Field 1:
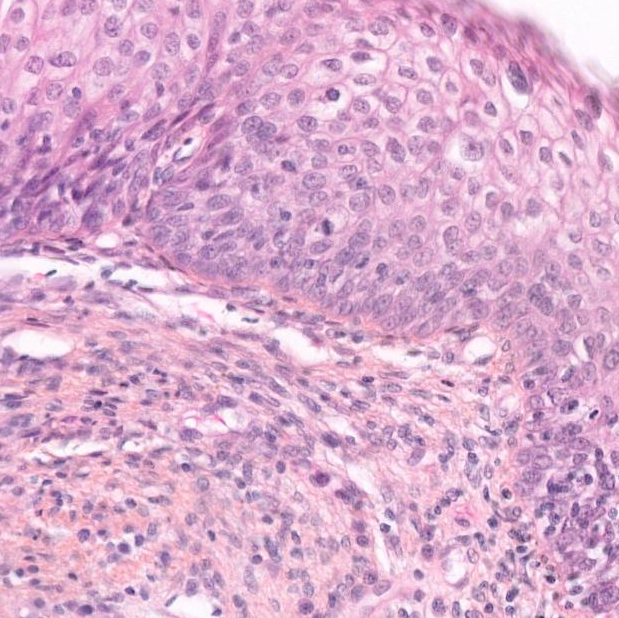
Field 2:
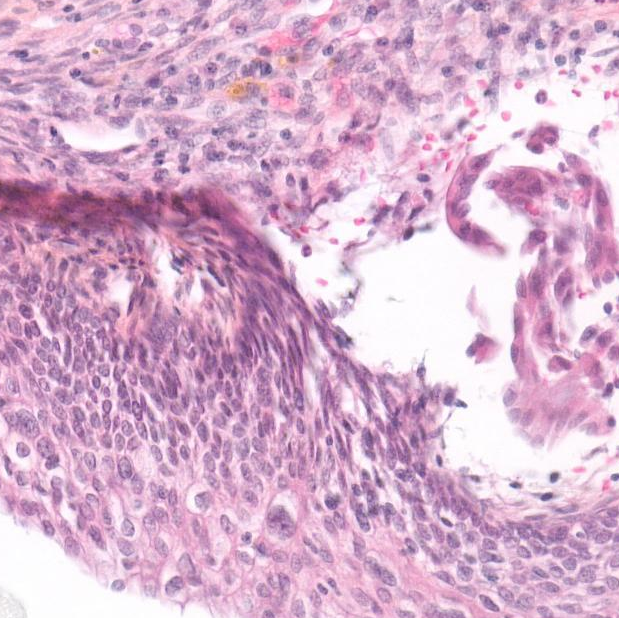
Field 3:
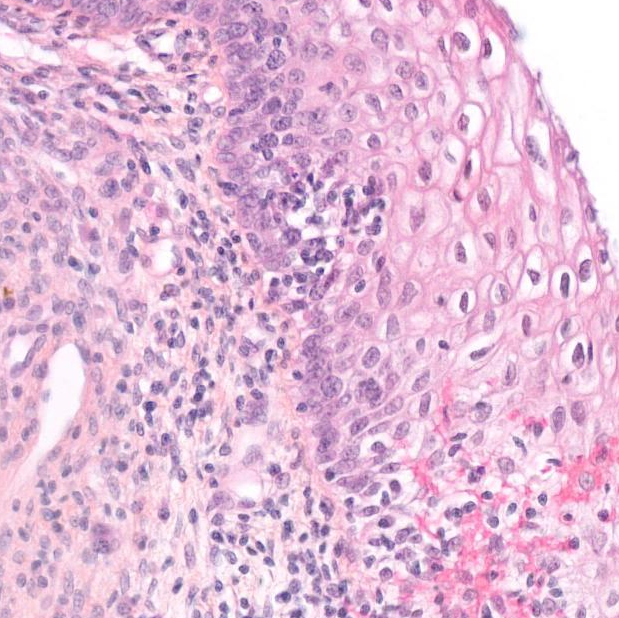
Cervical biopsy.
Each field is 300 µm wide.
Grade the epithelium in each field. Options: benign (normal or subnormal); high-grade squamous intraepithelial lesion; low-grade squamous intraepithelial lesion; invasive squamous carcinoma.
Field 1: low-grade squamous intraepithelial lesion.
Field 2: low-grade squamous intraepithelial lesion.
Field 3: low-grade squamous intraepithelial lesion.